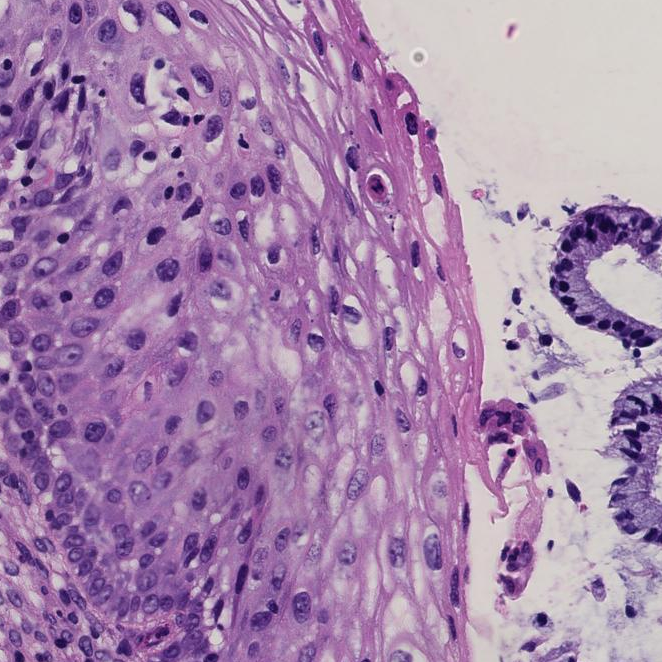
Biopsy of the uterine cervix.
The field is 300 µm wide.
LSIL (low-grade squamous intraepithelial lesion).